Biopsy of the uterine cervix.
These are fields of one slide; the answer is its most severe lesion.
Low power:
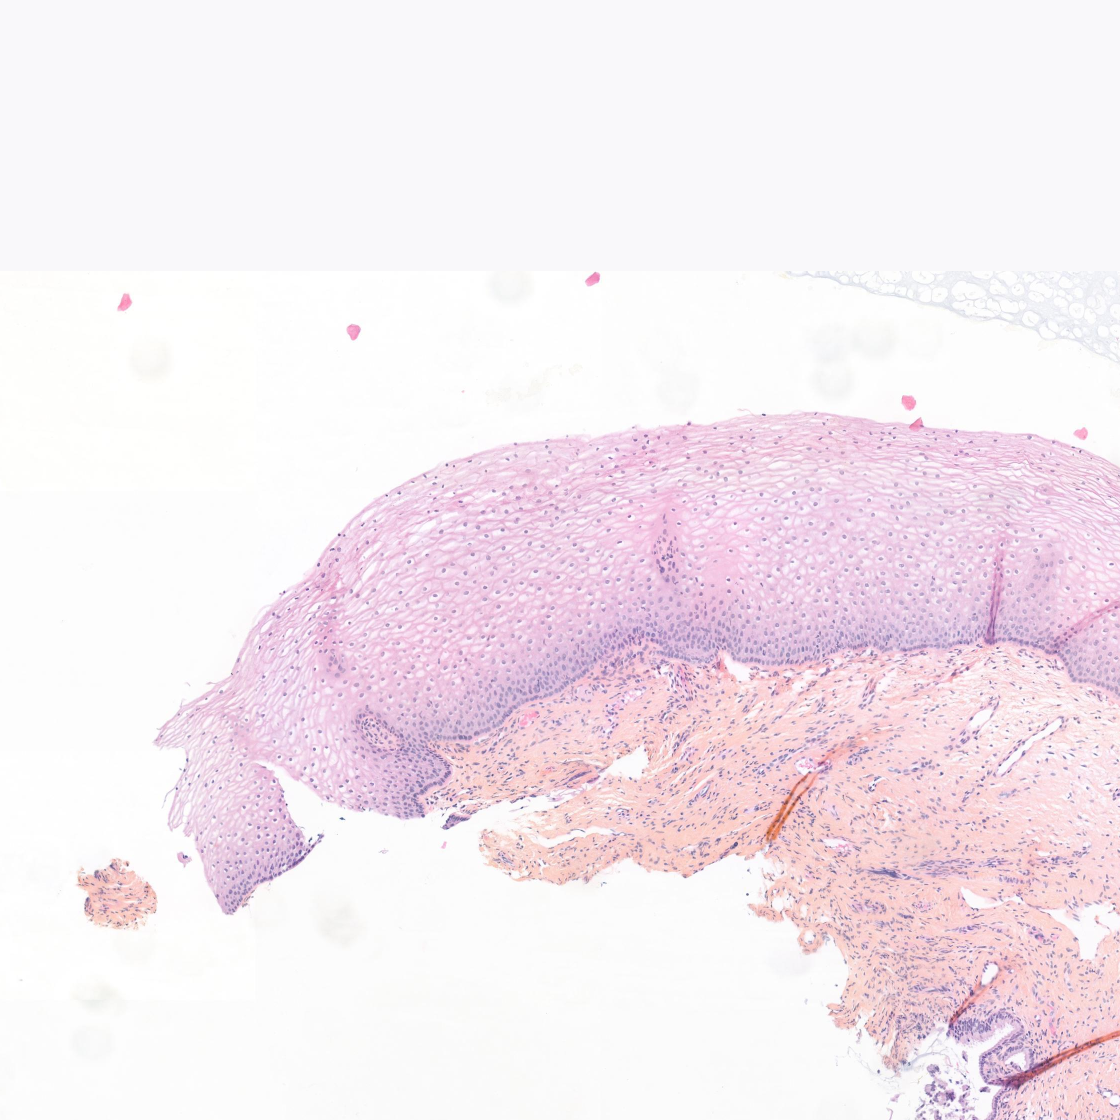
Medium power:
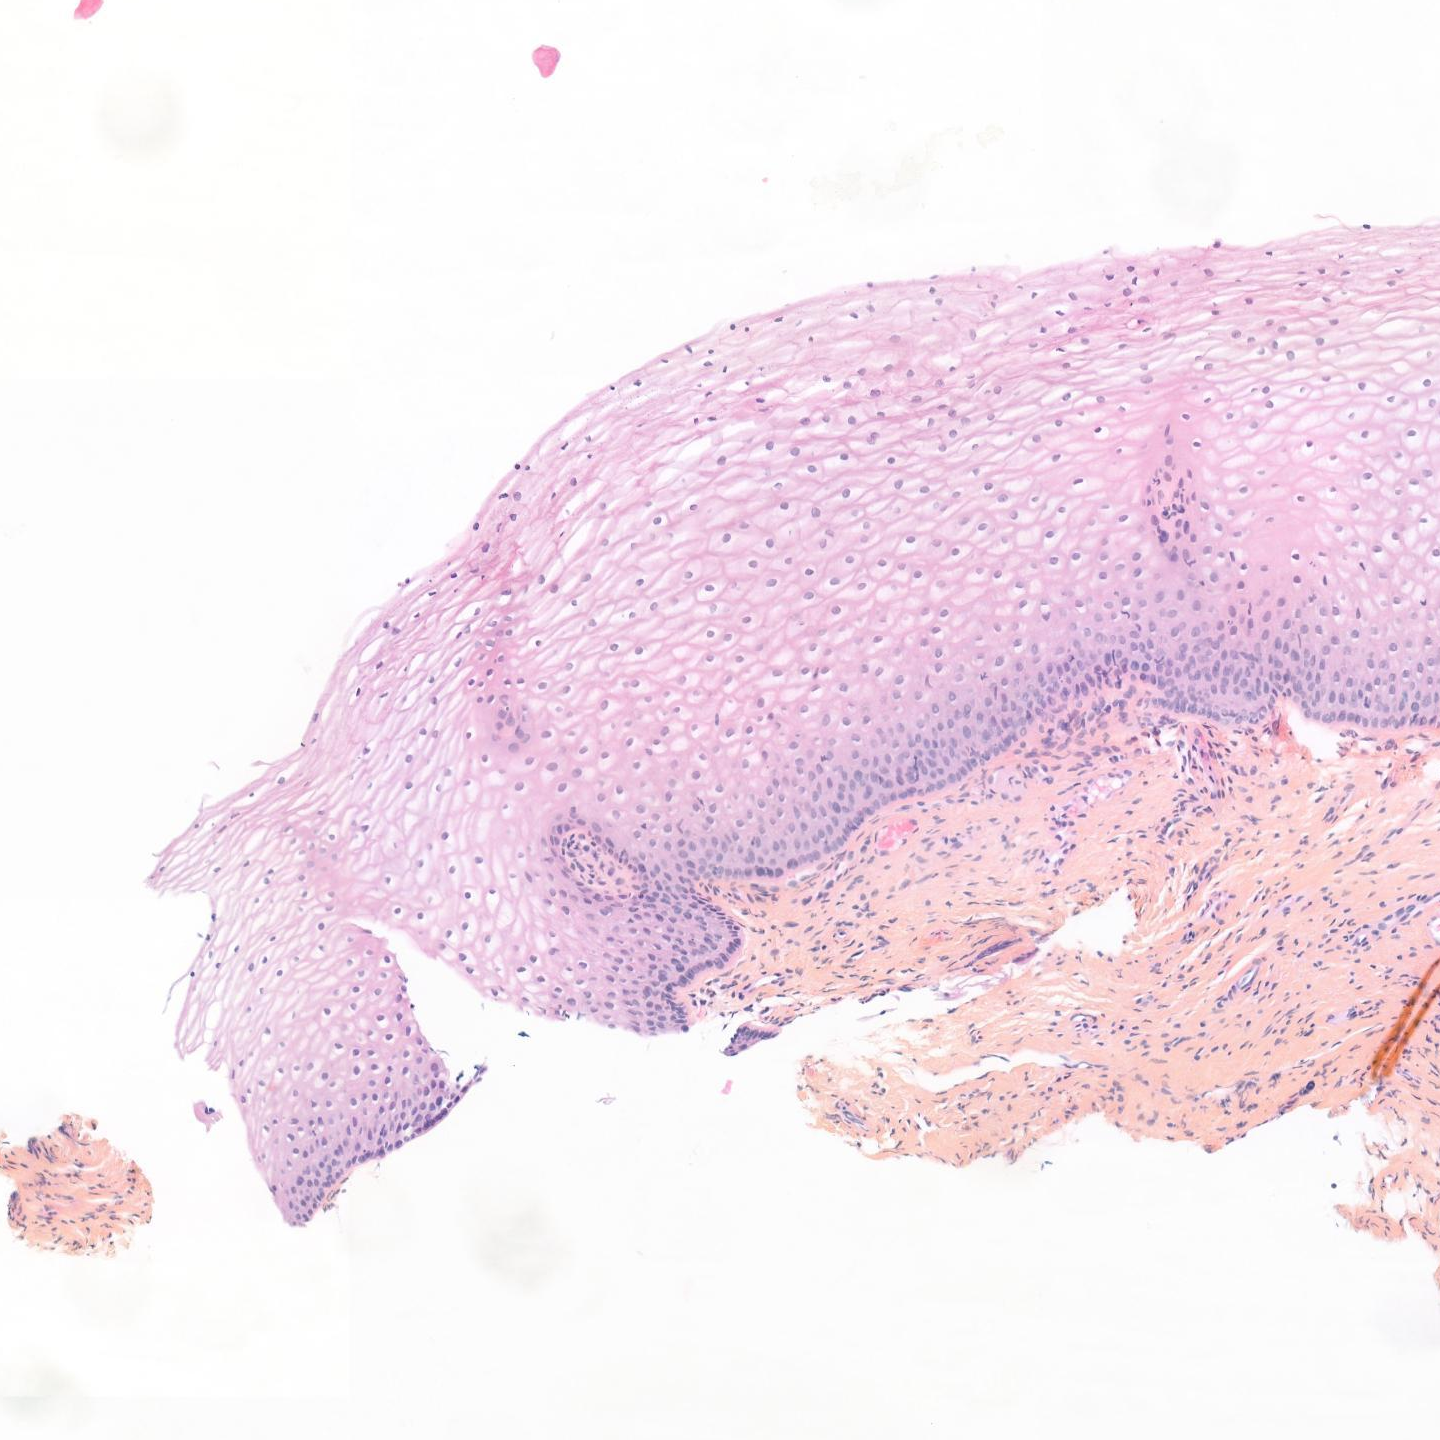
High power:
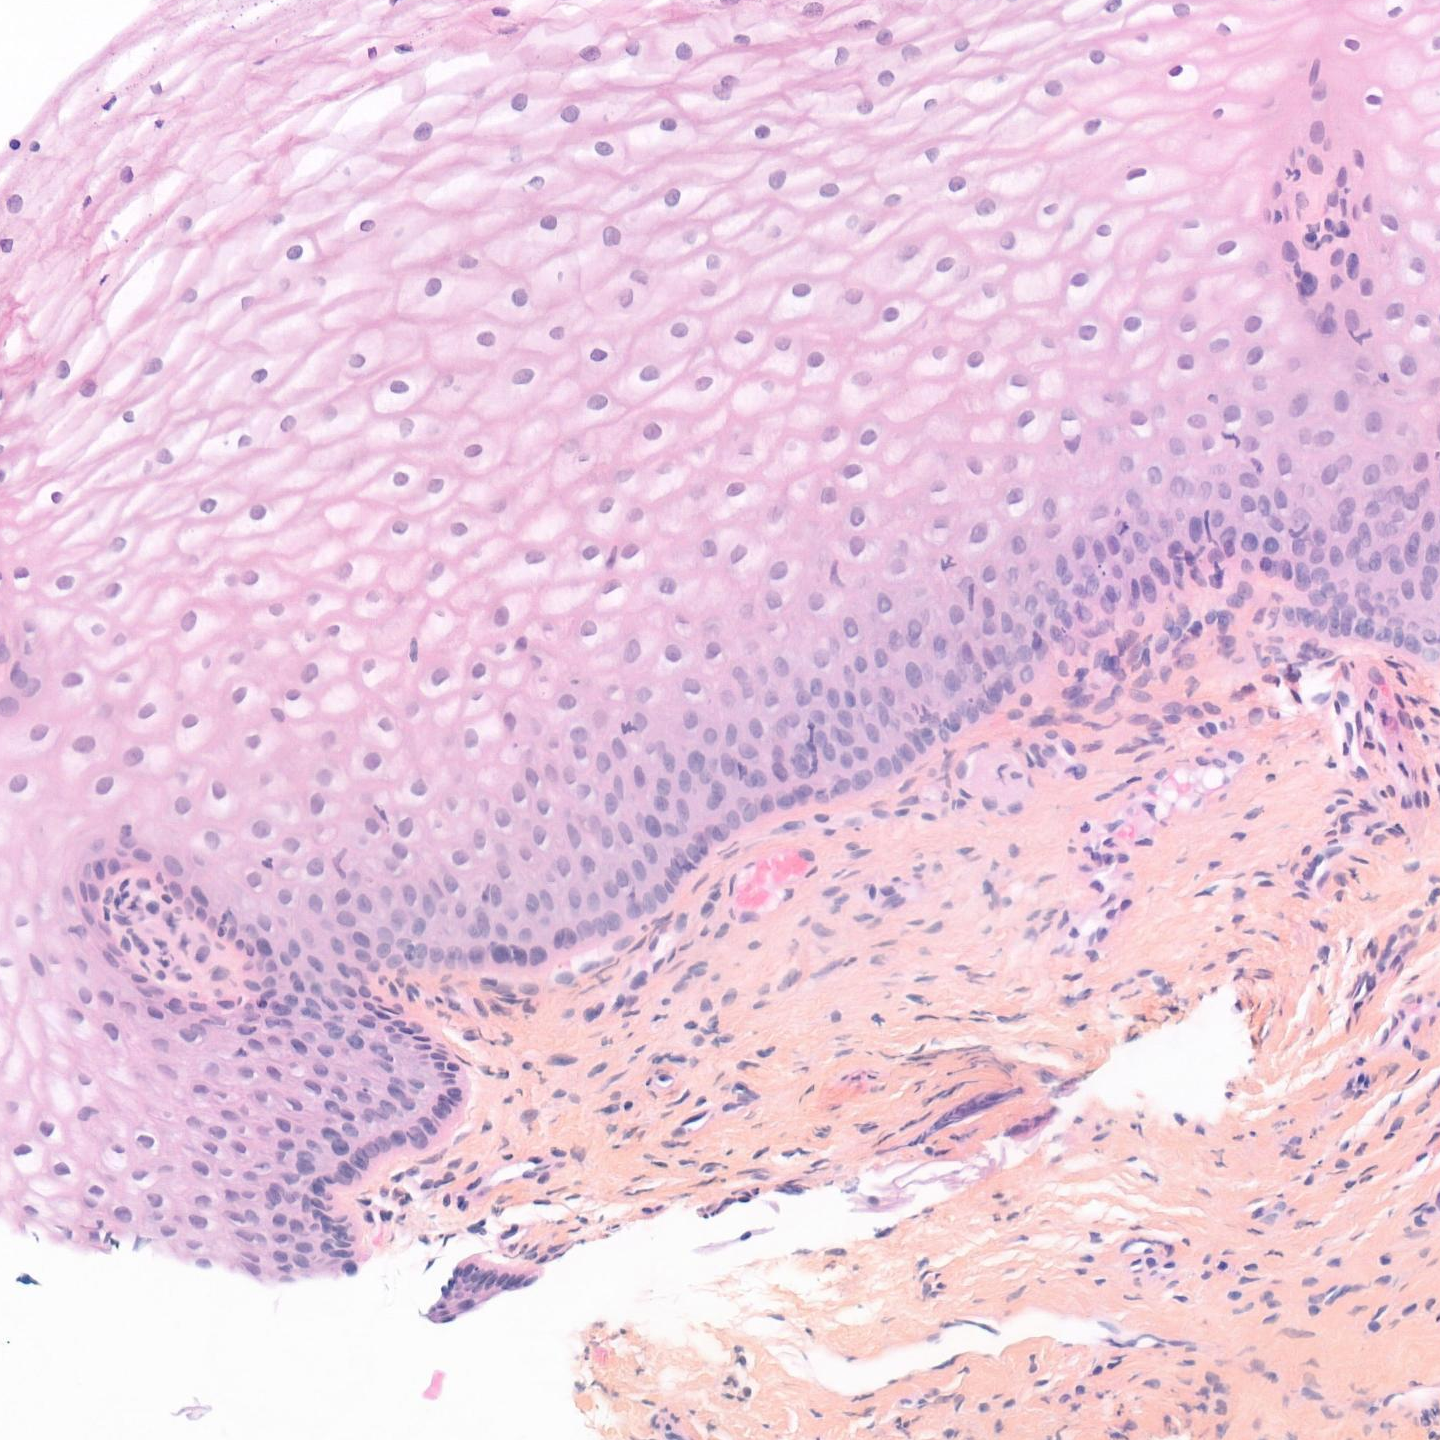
Most severe finding on the slide: benign.